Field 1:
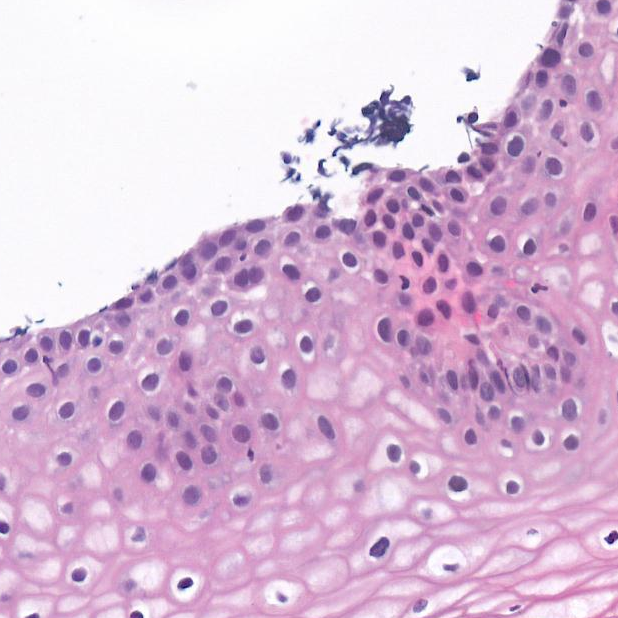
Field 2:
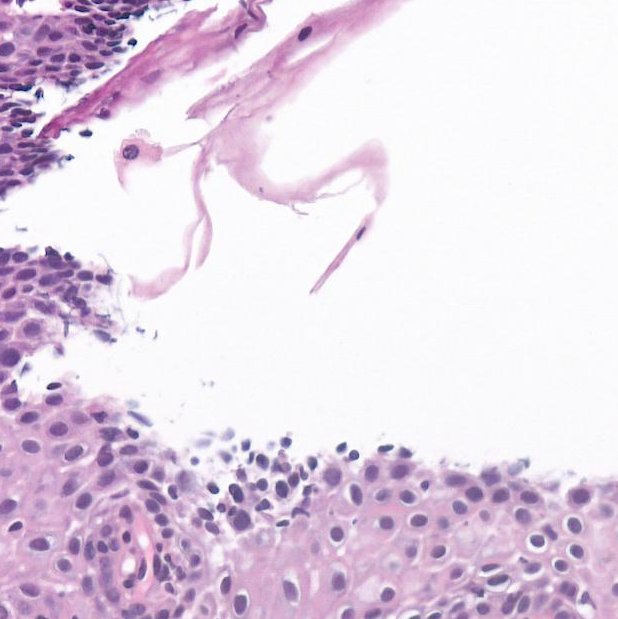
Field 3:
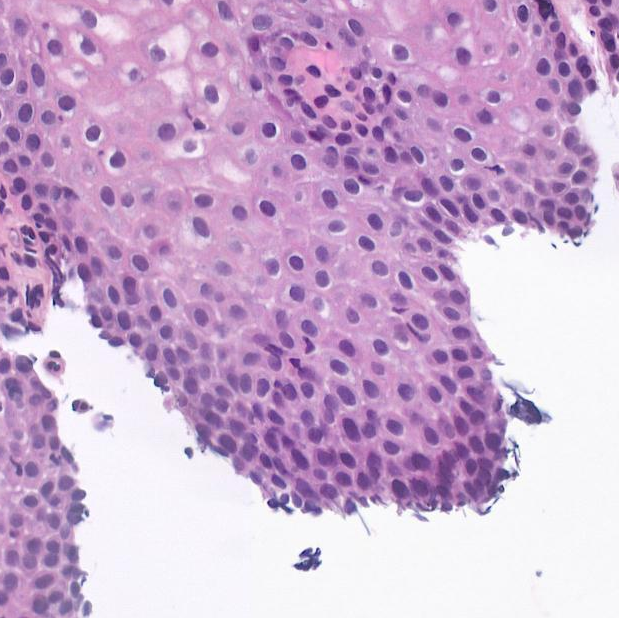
Cervical biopsy.
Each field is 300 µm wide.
Field 1: benign (normal or subnormal).
Field 2: benign (normal or subnormal).
Field 3: benign (normal or subnormal).